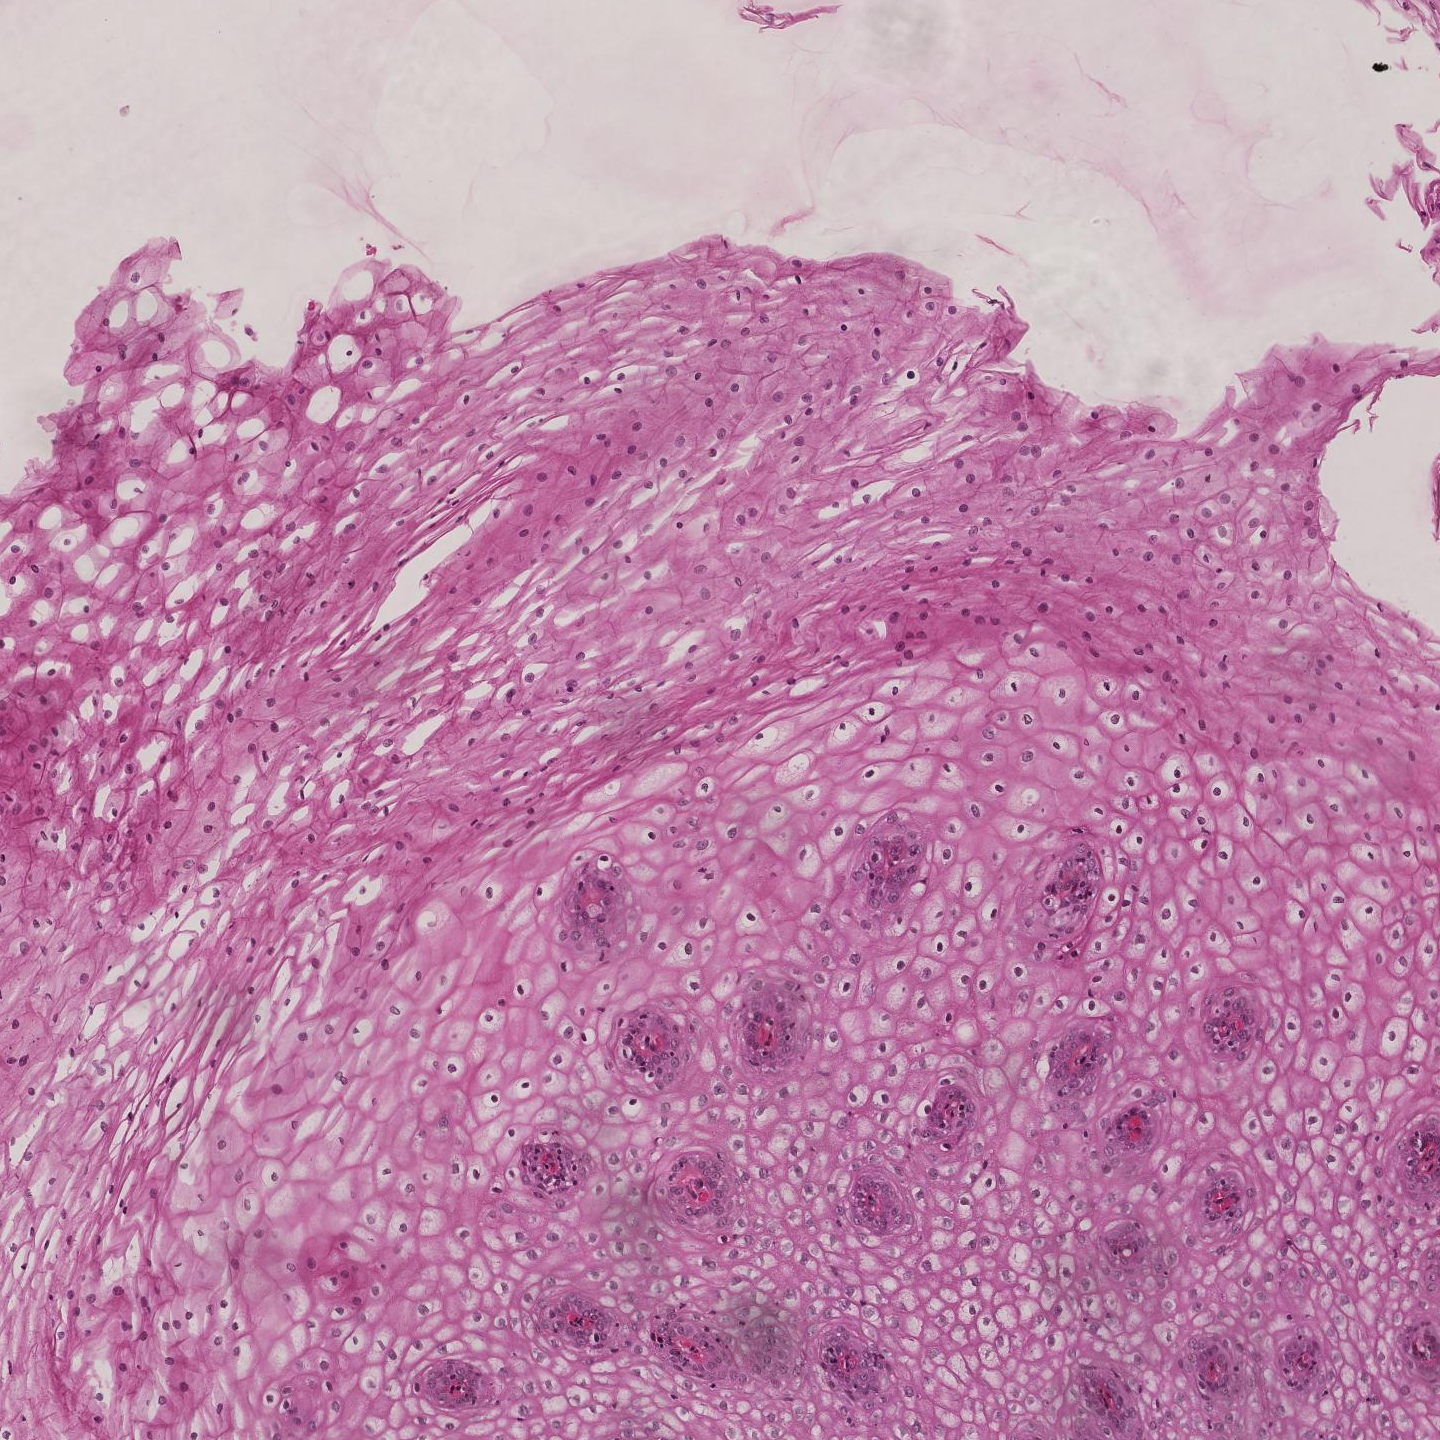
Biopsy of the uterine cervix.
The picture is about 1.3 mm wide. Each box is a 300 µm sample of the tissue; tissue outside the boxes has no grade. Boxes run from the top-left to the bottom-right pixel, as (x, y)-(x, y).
Benign: (926, 724)-(1257, 1055)